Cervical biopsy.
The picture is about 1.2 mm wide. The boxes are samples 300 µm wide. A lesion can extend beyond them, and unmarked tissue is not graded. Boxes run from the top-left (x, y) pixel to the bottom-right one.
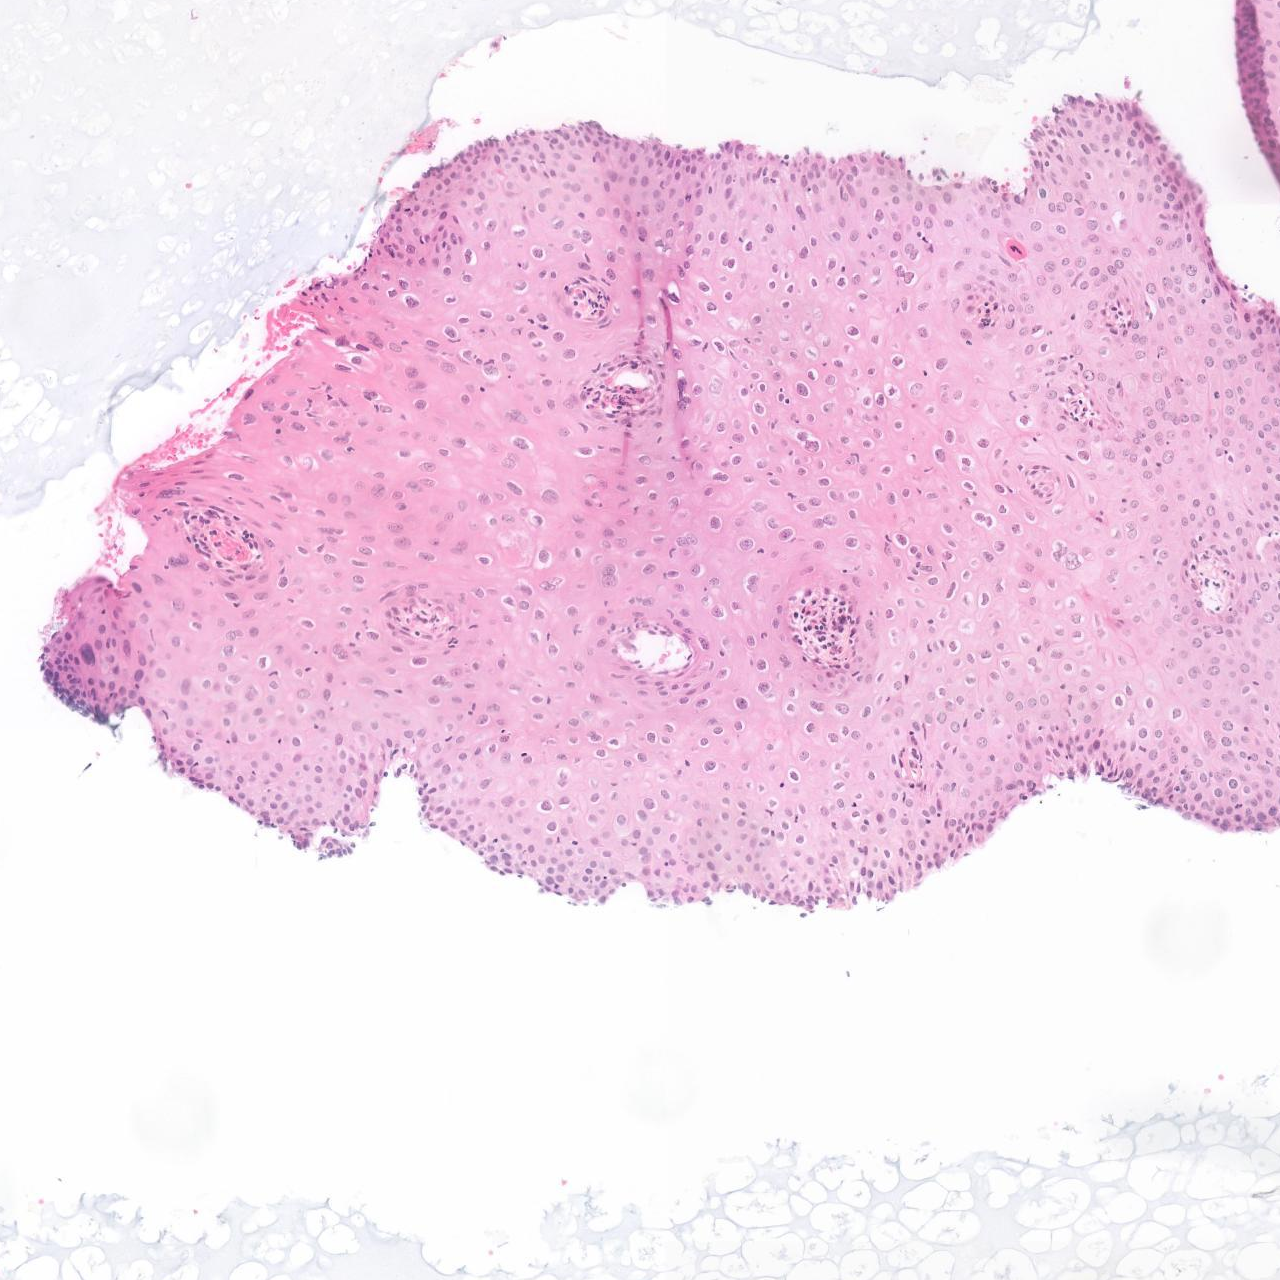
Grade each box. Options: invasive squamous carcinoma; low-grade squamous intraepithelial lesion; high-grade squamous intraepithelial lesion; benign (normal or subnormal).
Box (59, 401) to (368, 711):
Low-grade squamous intraepithelial lesion.
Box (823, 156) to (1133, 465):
Low-grade squamous intraepithelial lesion.
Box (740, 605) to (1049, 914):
Low-grade squamous intraepithelial lesion.